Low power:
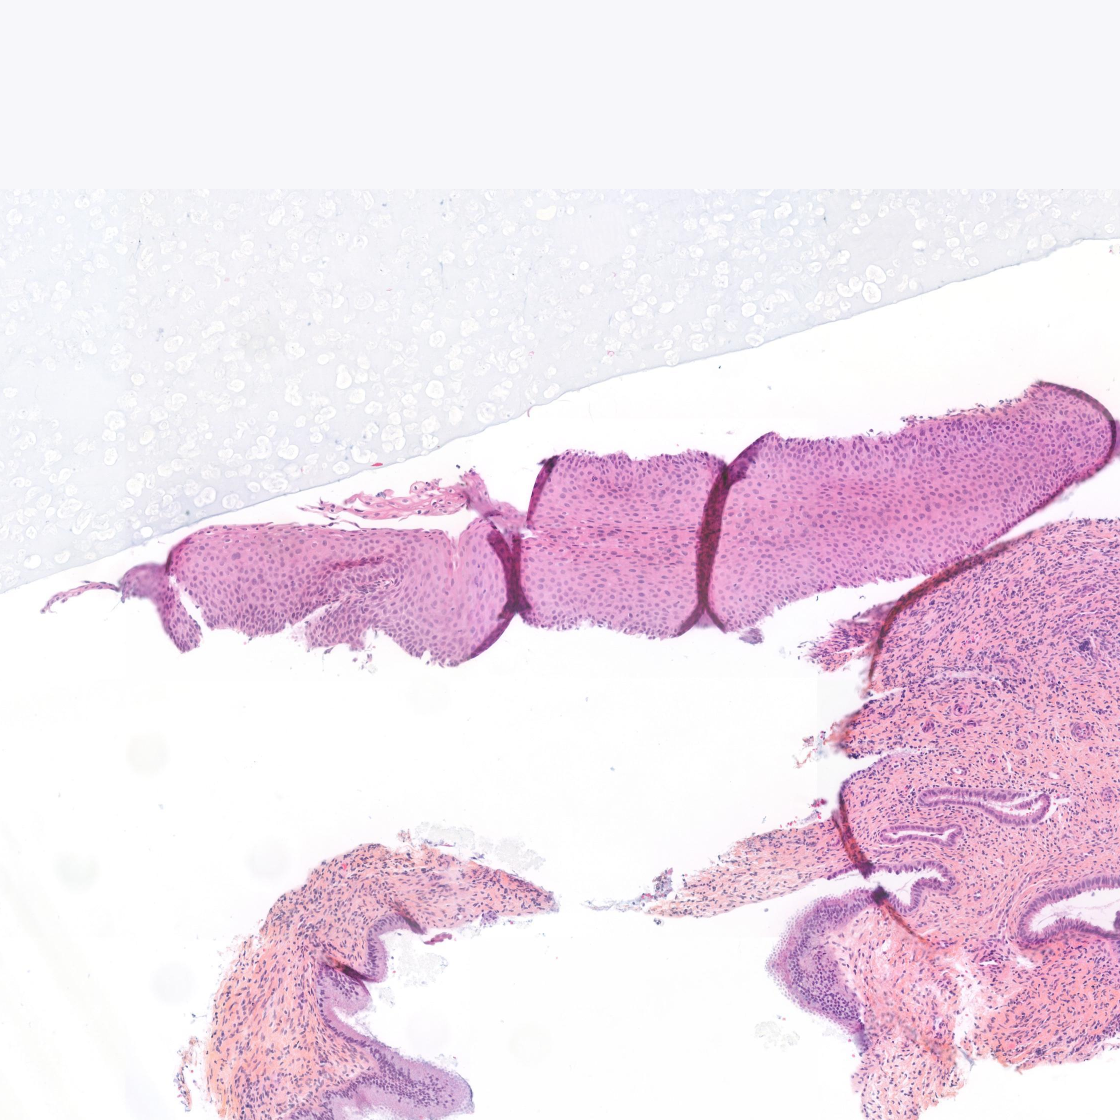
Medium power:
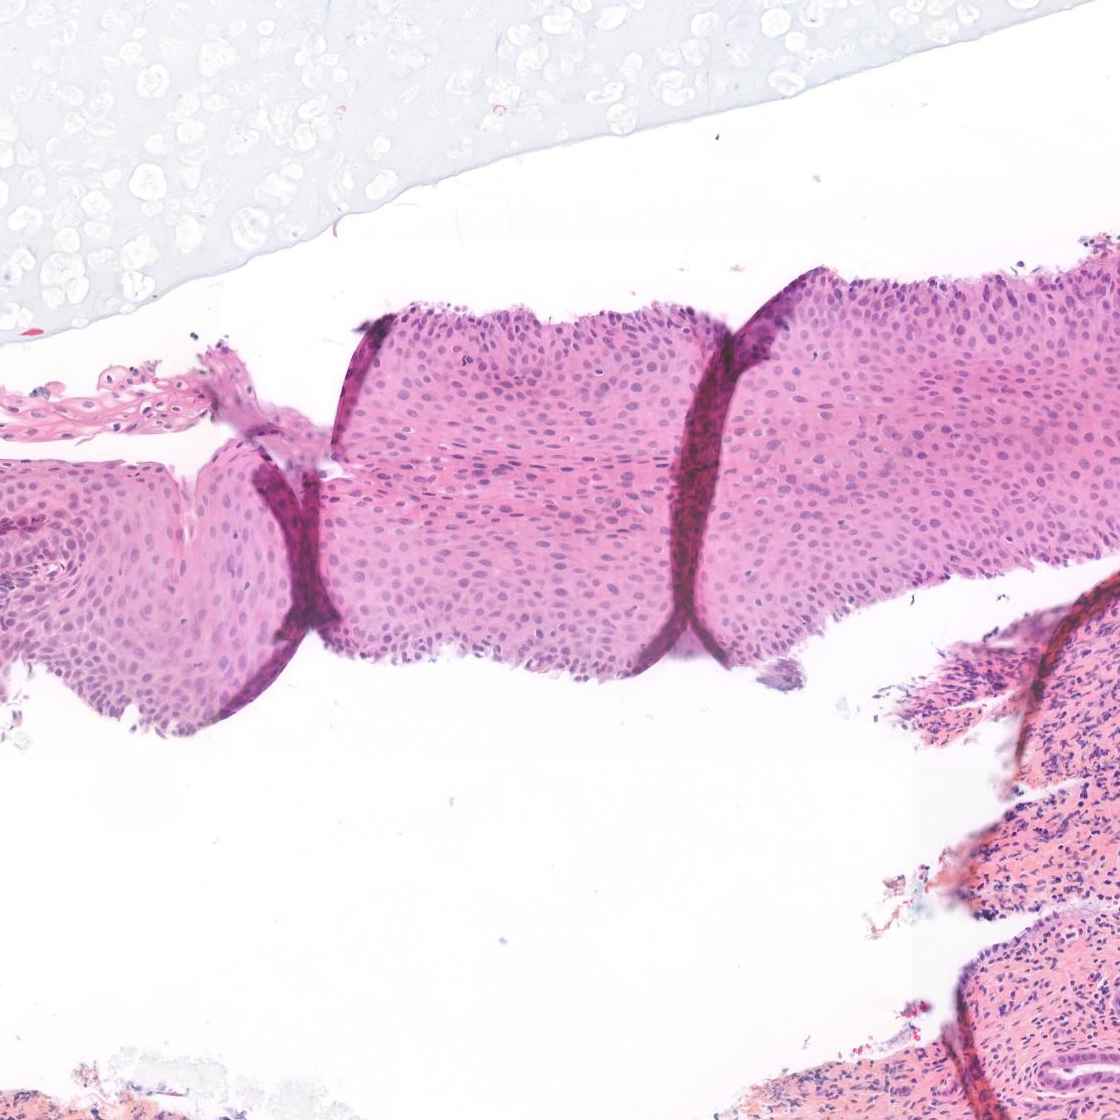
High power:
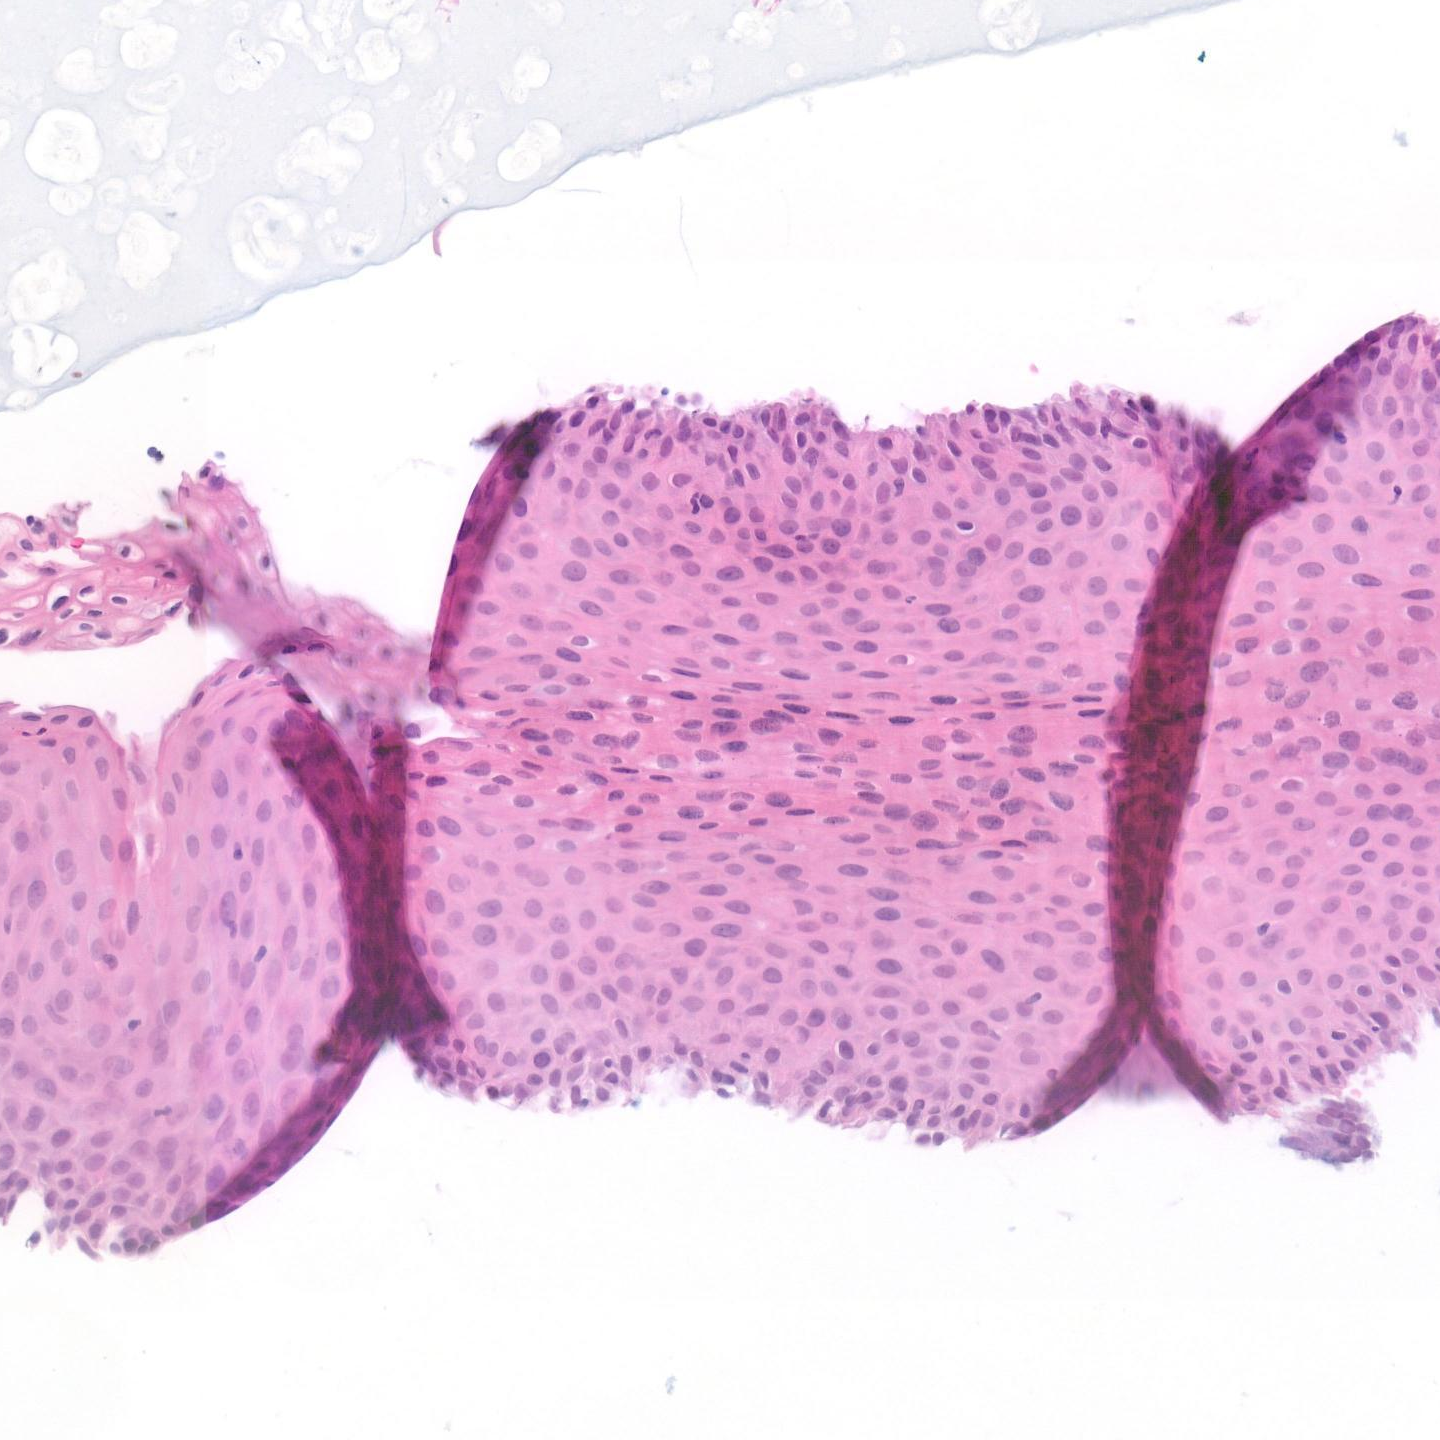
Biopsy of the uterine cervix.
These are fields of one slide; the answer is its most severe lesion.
HSIL (high-grade squamous intraepithelial lesion).